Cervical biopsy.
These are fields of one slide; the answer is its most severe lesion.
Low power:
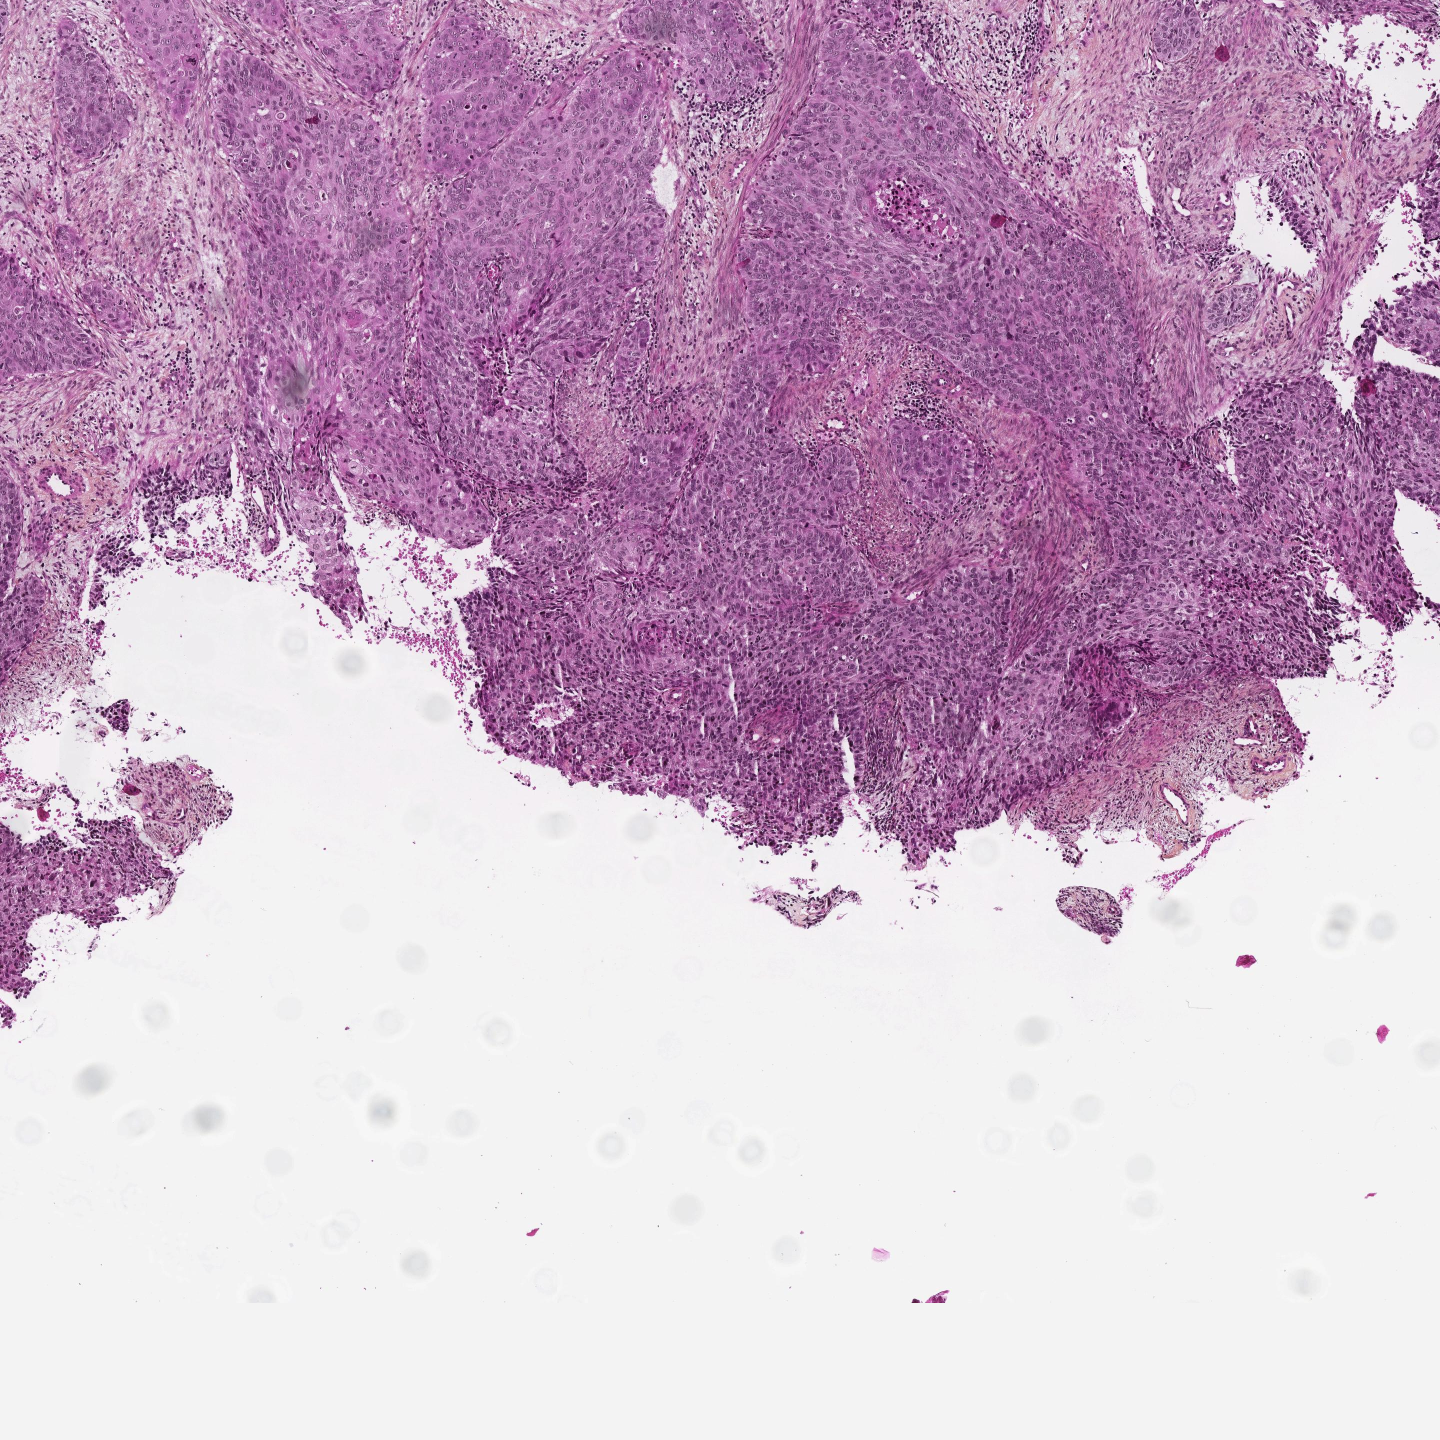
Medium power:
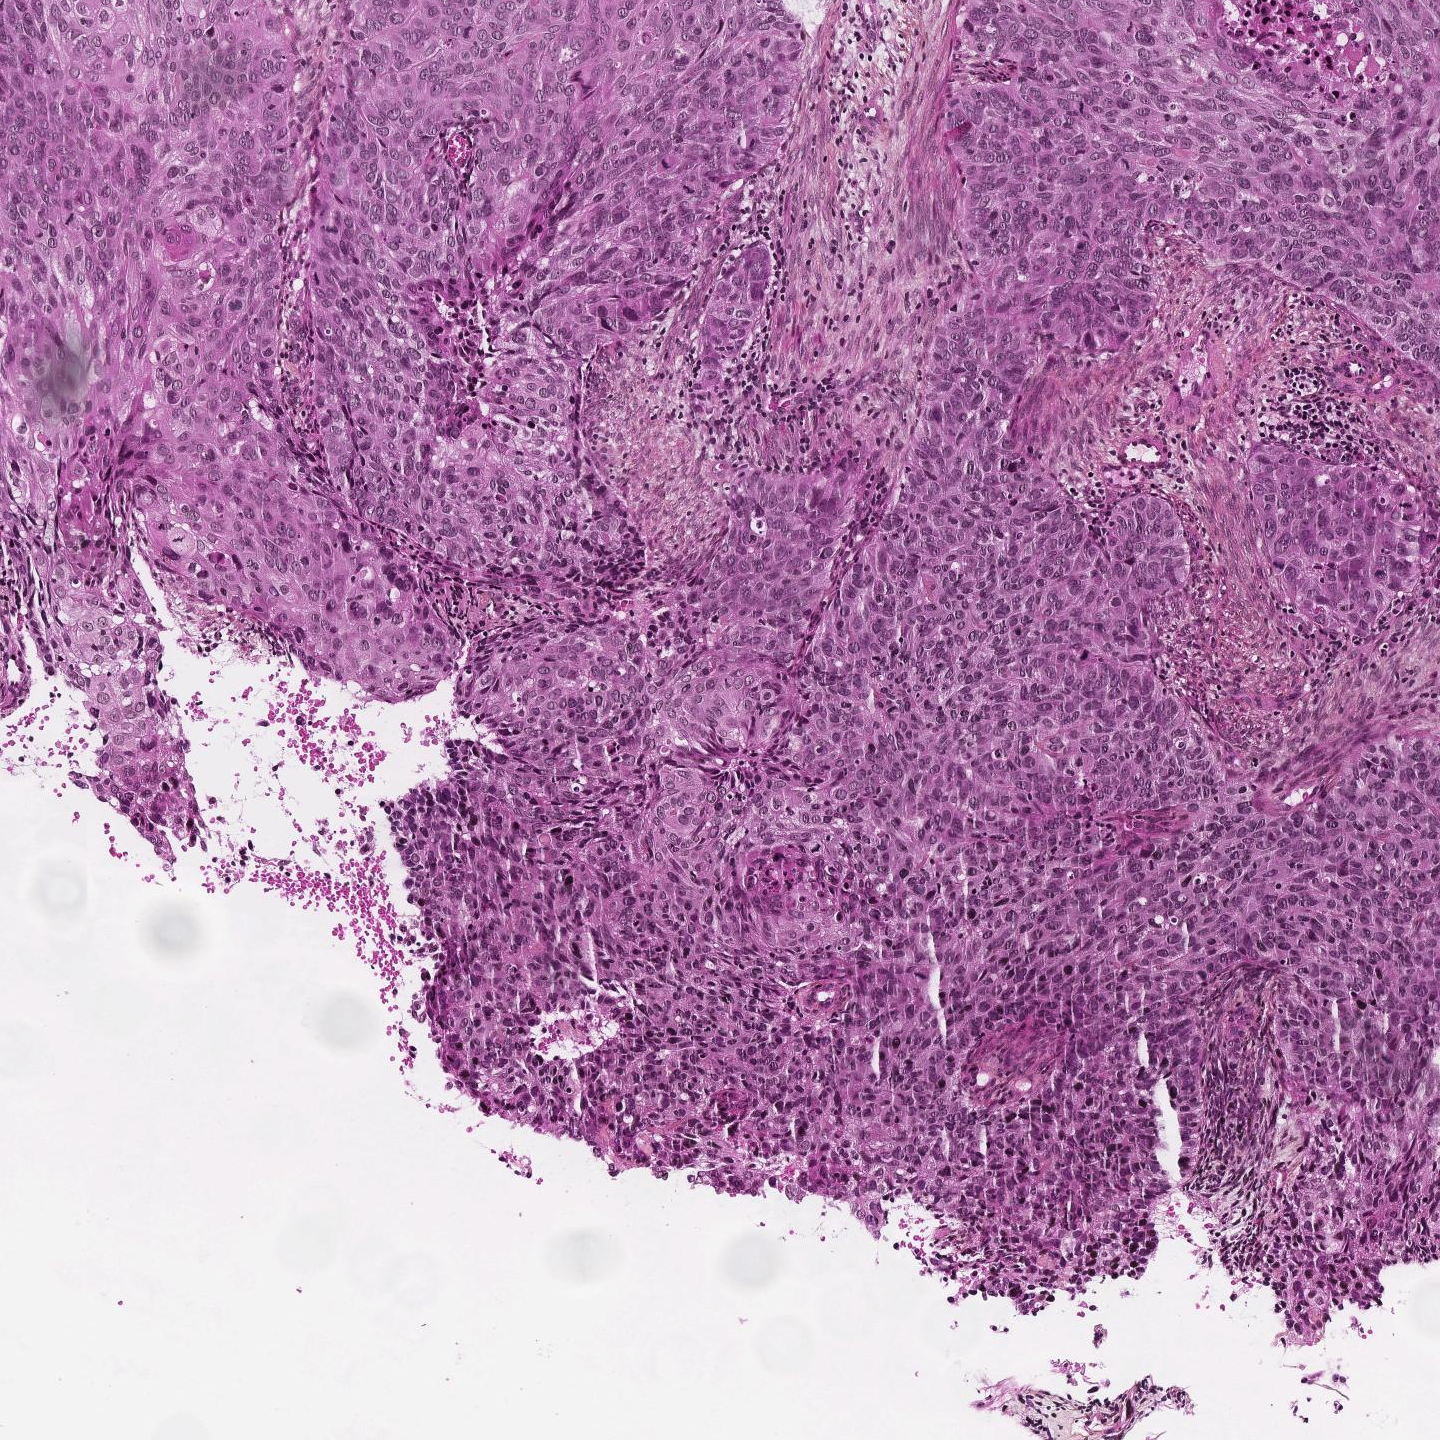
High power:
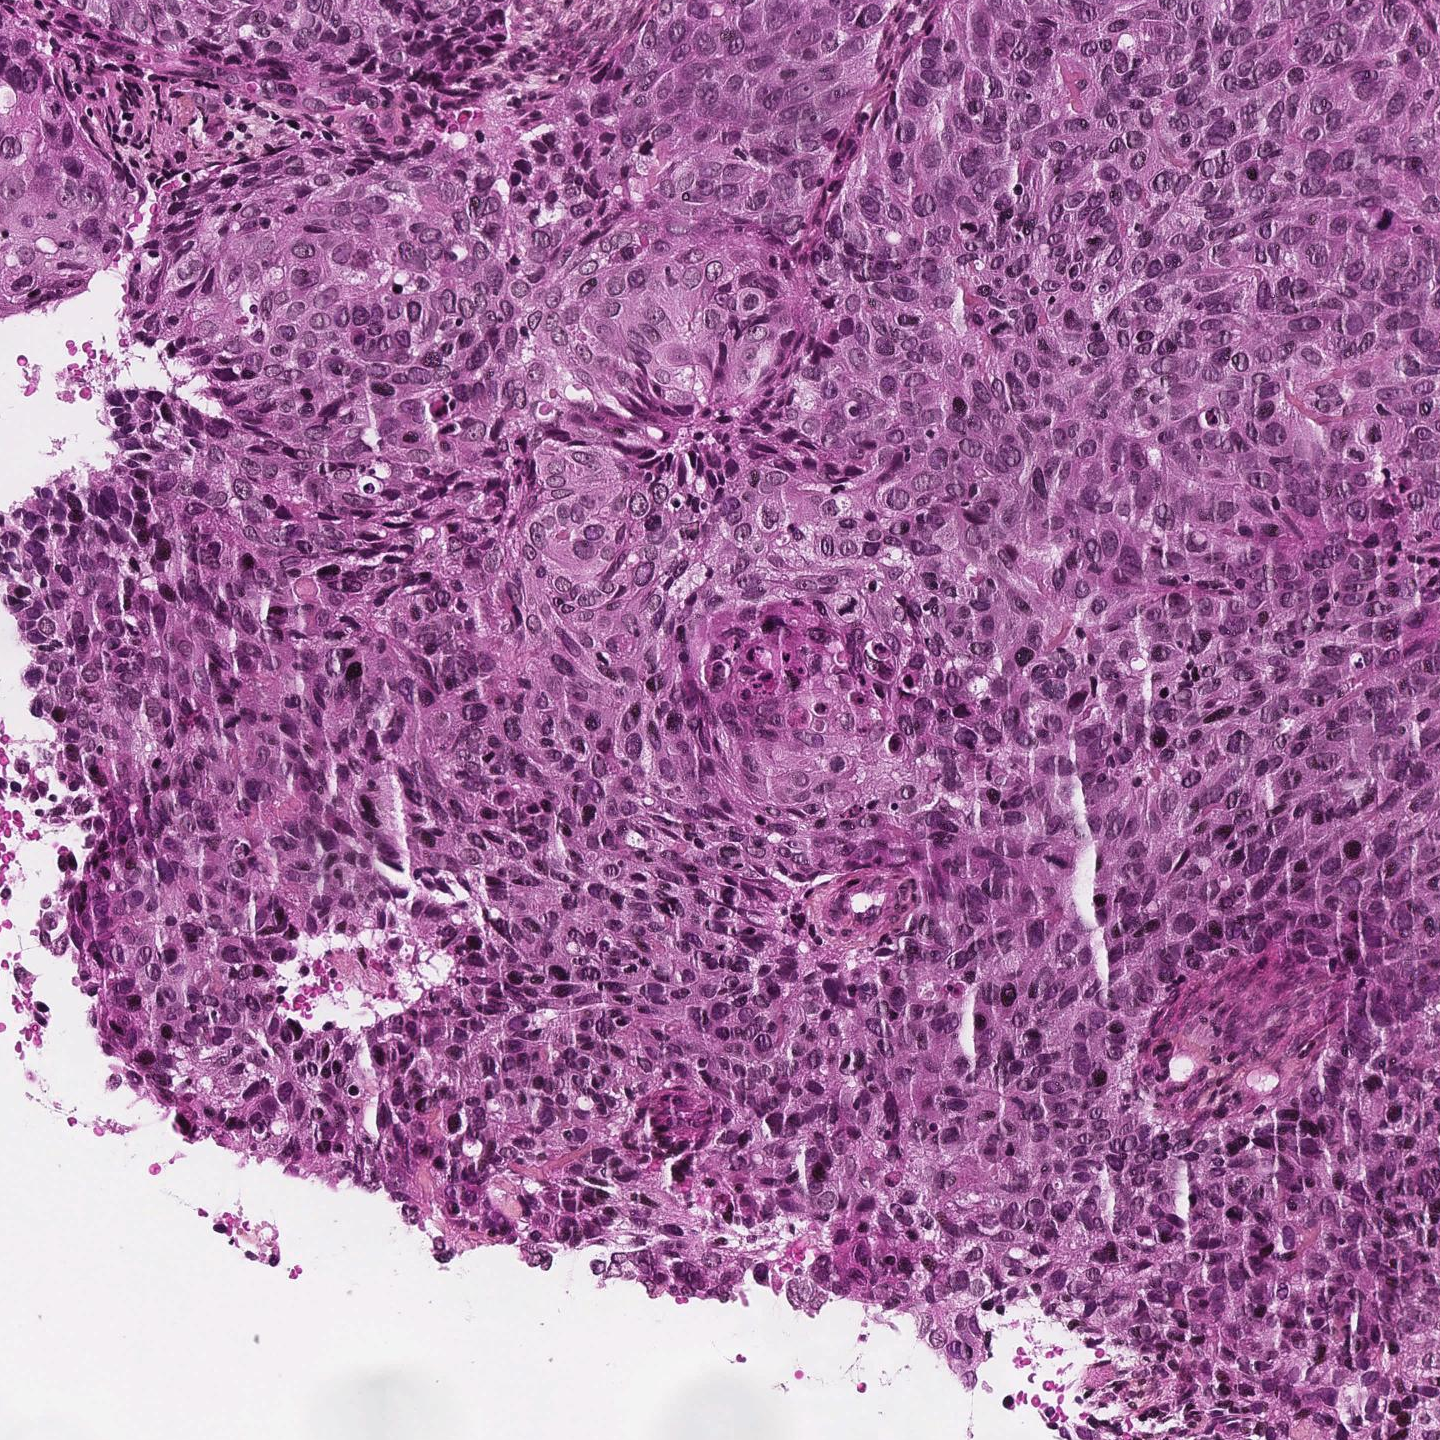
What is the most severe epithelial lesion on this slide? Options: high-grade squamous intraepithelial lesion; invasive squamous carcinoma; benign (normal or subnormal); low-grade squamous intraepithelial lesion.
Invasive squamous carcinoma.